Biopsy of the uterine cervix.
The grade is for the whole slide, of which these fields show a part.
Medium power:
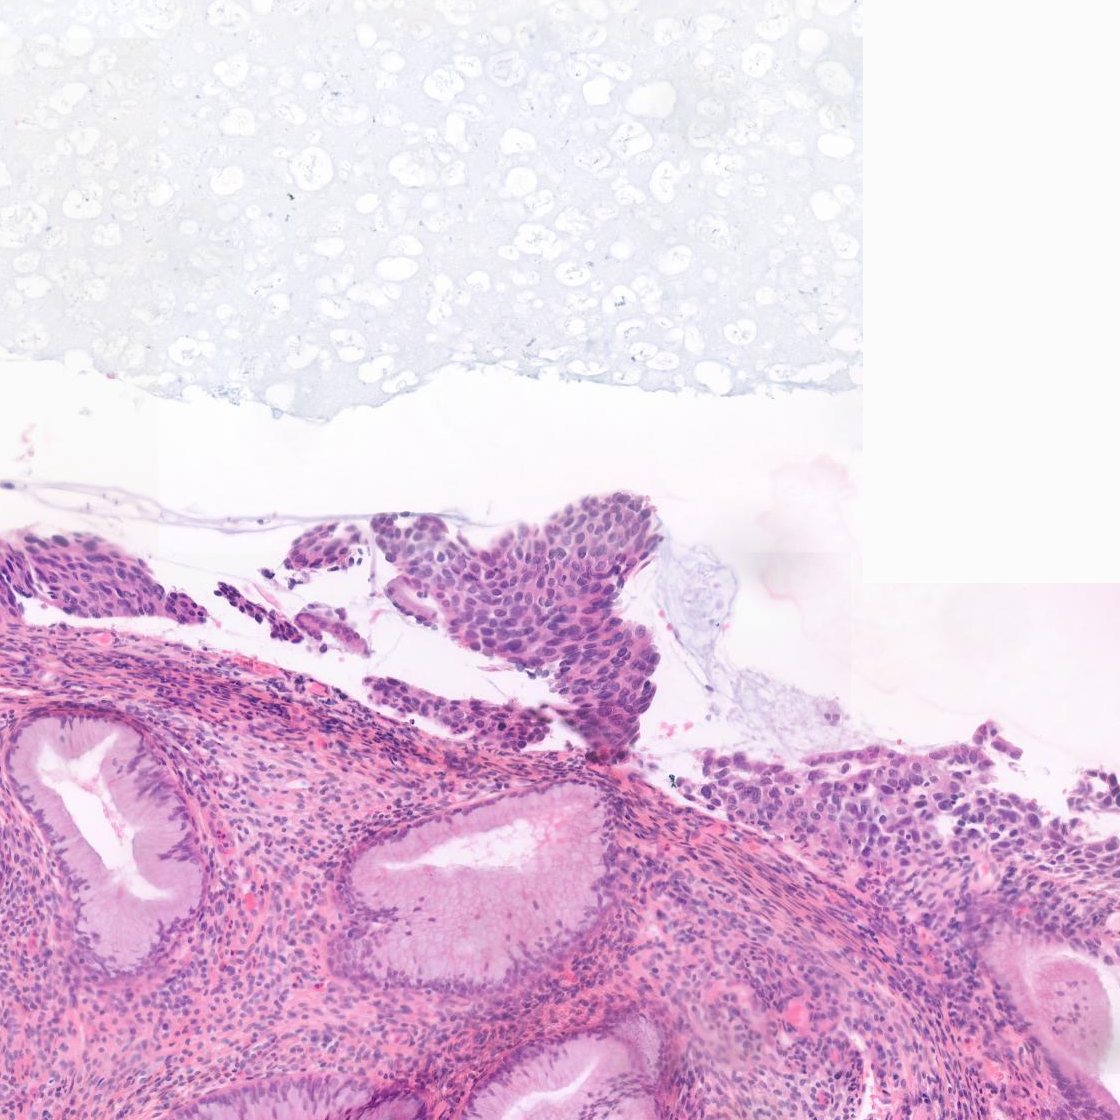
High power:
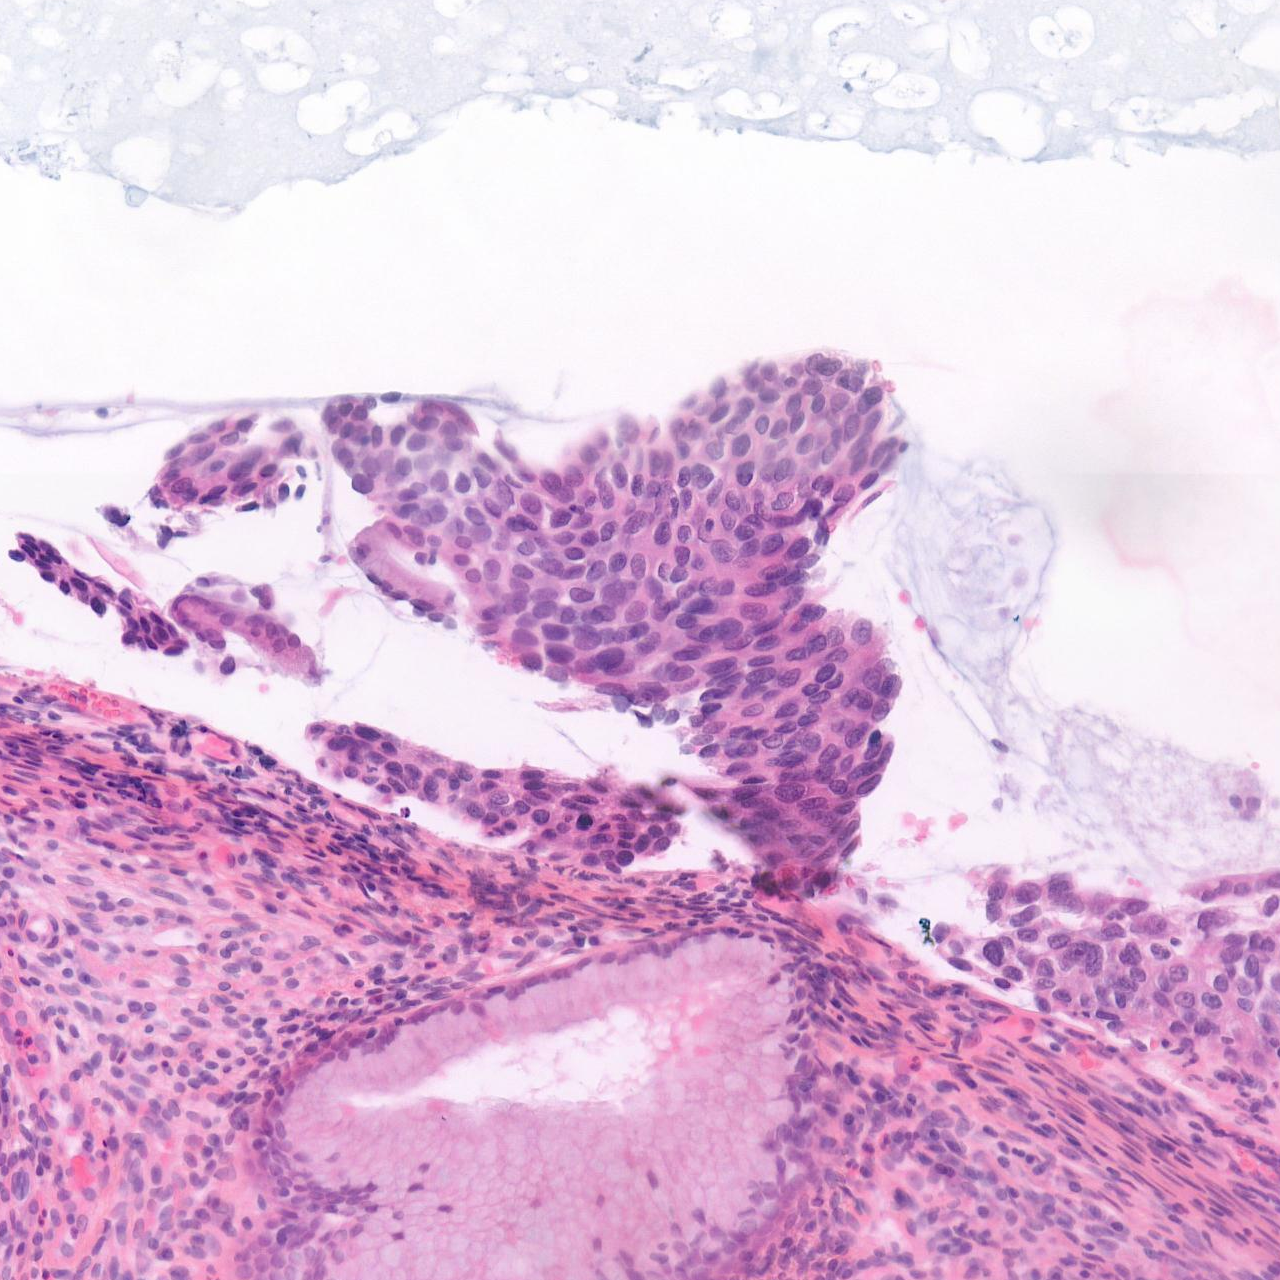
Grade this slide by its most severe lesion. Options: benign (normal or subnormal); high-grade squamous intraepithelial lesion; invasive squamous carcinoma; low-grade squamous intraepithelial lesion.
High-grade squamous intraepithelial lesion.